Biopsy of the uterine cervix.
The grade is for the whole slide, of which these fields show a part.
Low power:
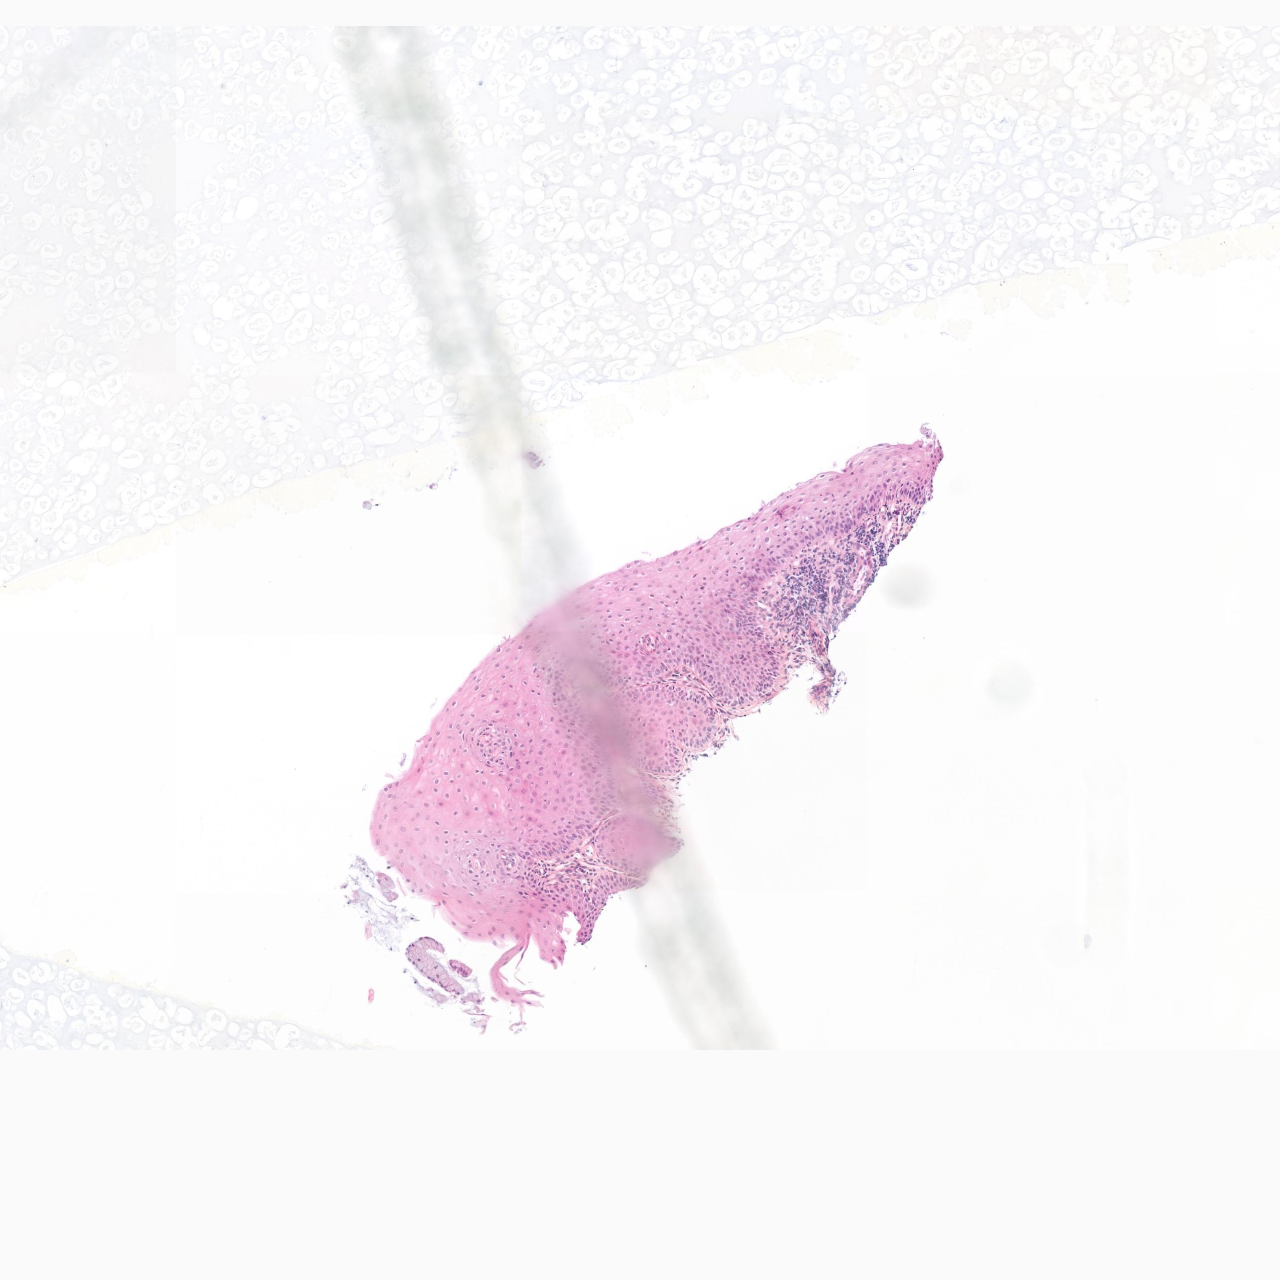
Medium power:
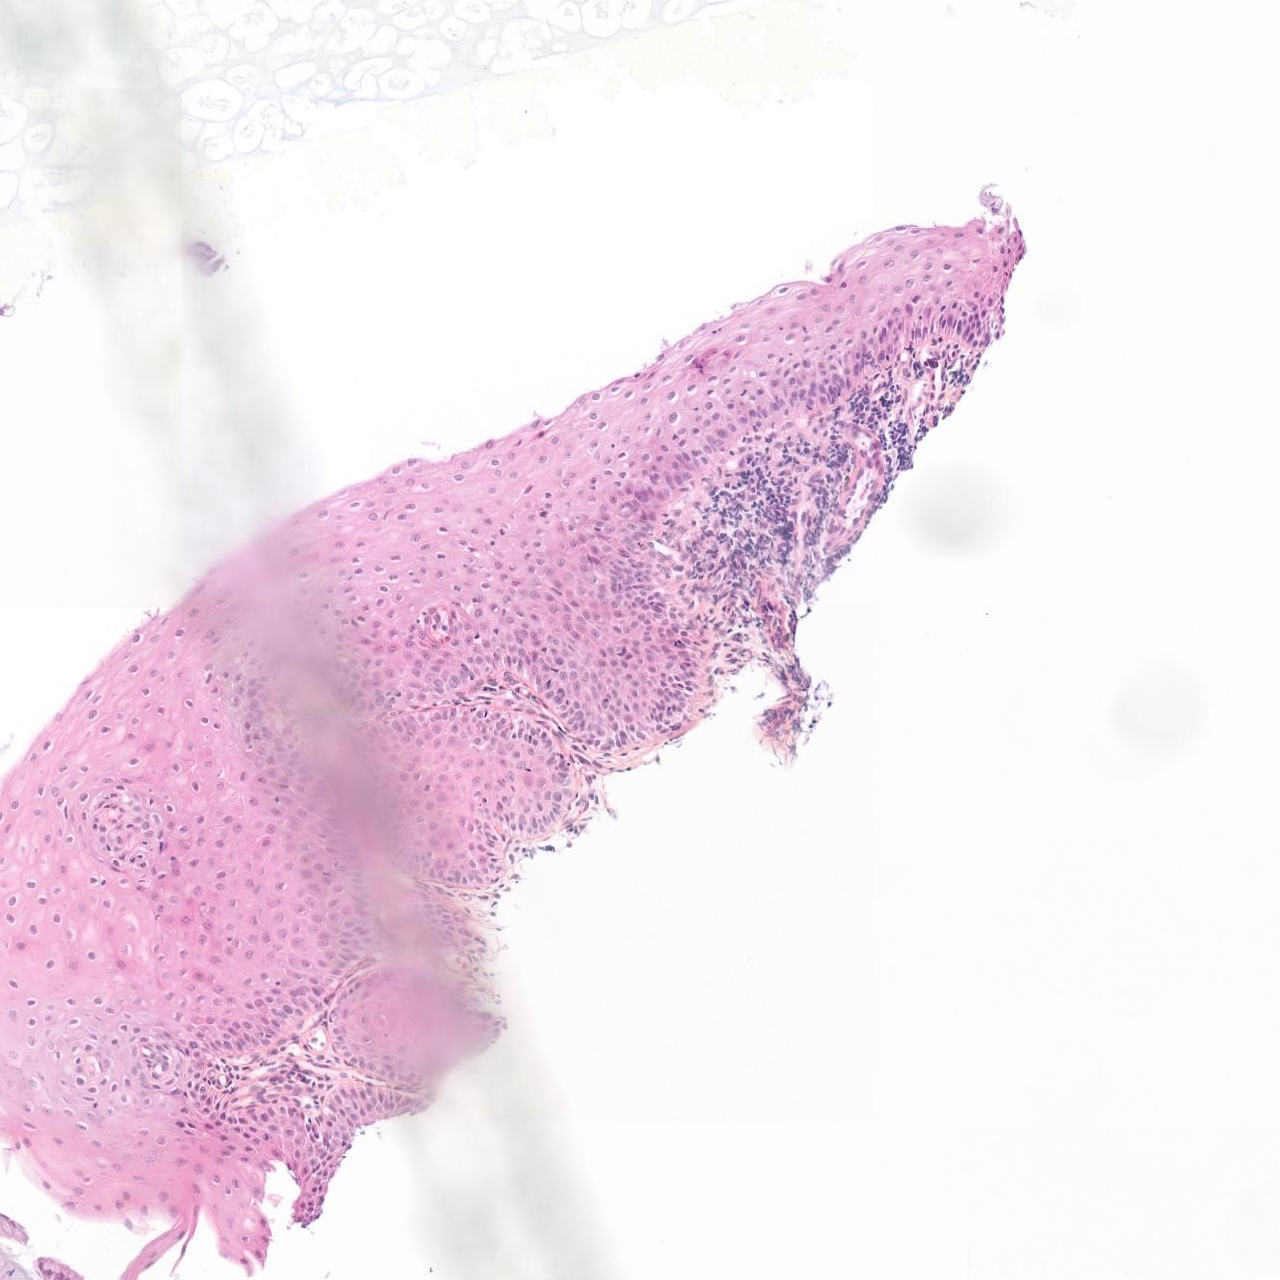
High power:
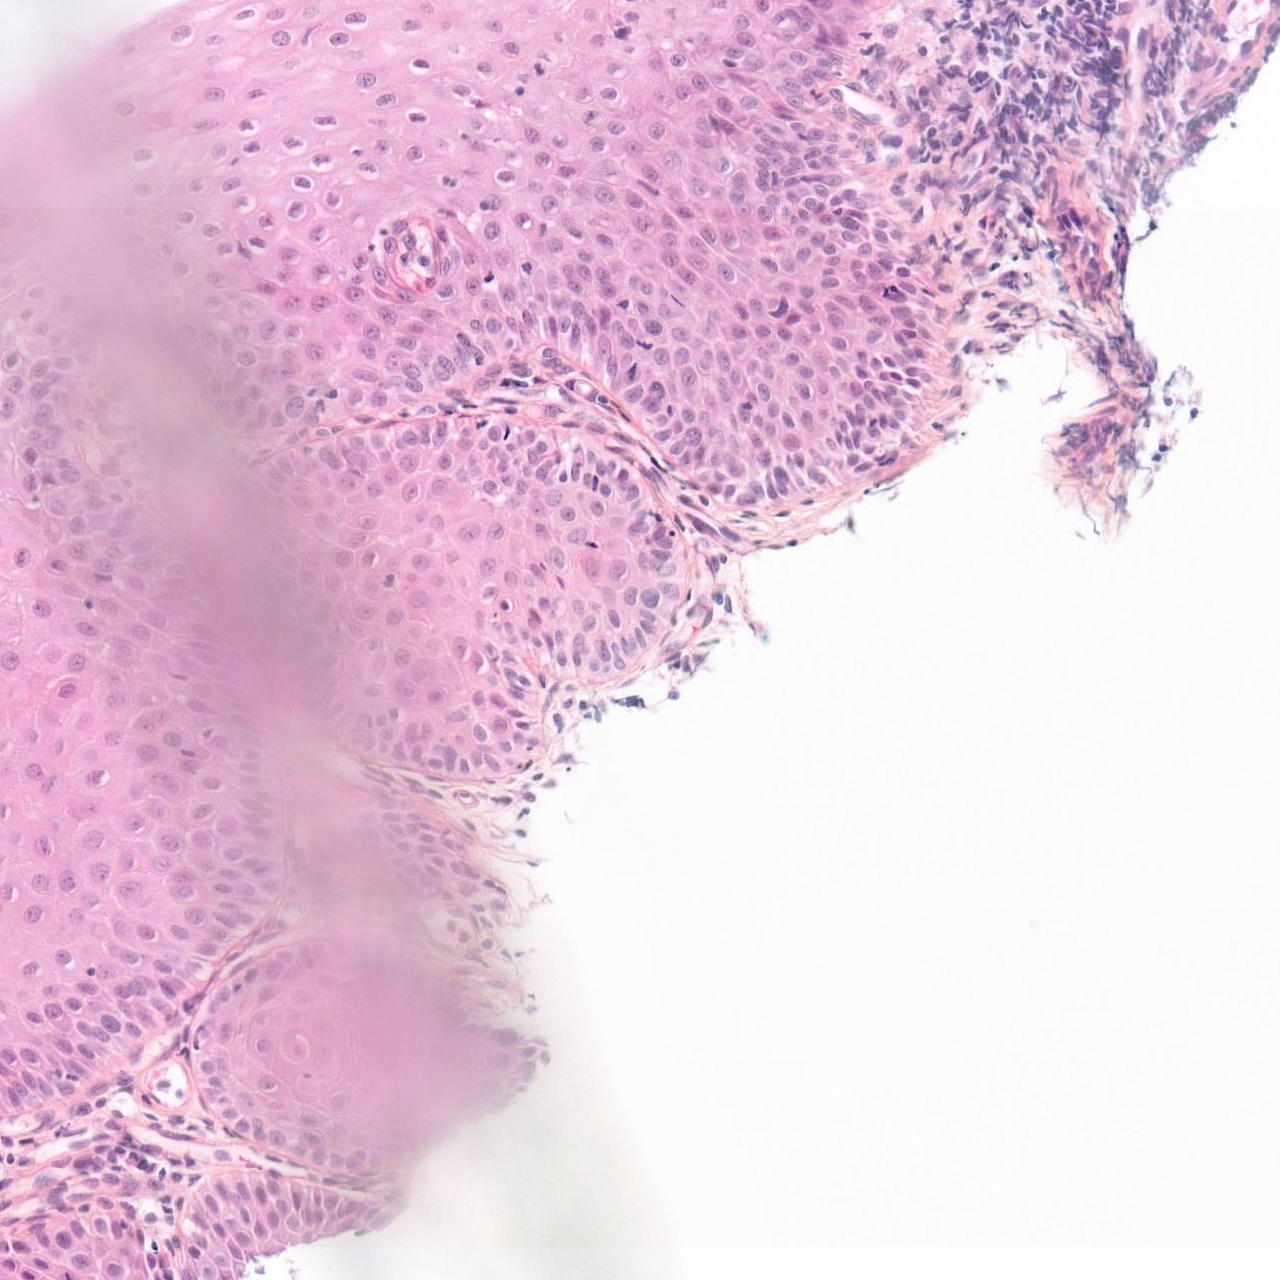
Most severe finding on the slide: benign.